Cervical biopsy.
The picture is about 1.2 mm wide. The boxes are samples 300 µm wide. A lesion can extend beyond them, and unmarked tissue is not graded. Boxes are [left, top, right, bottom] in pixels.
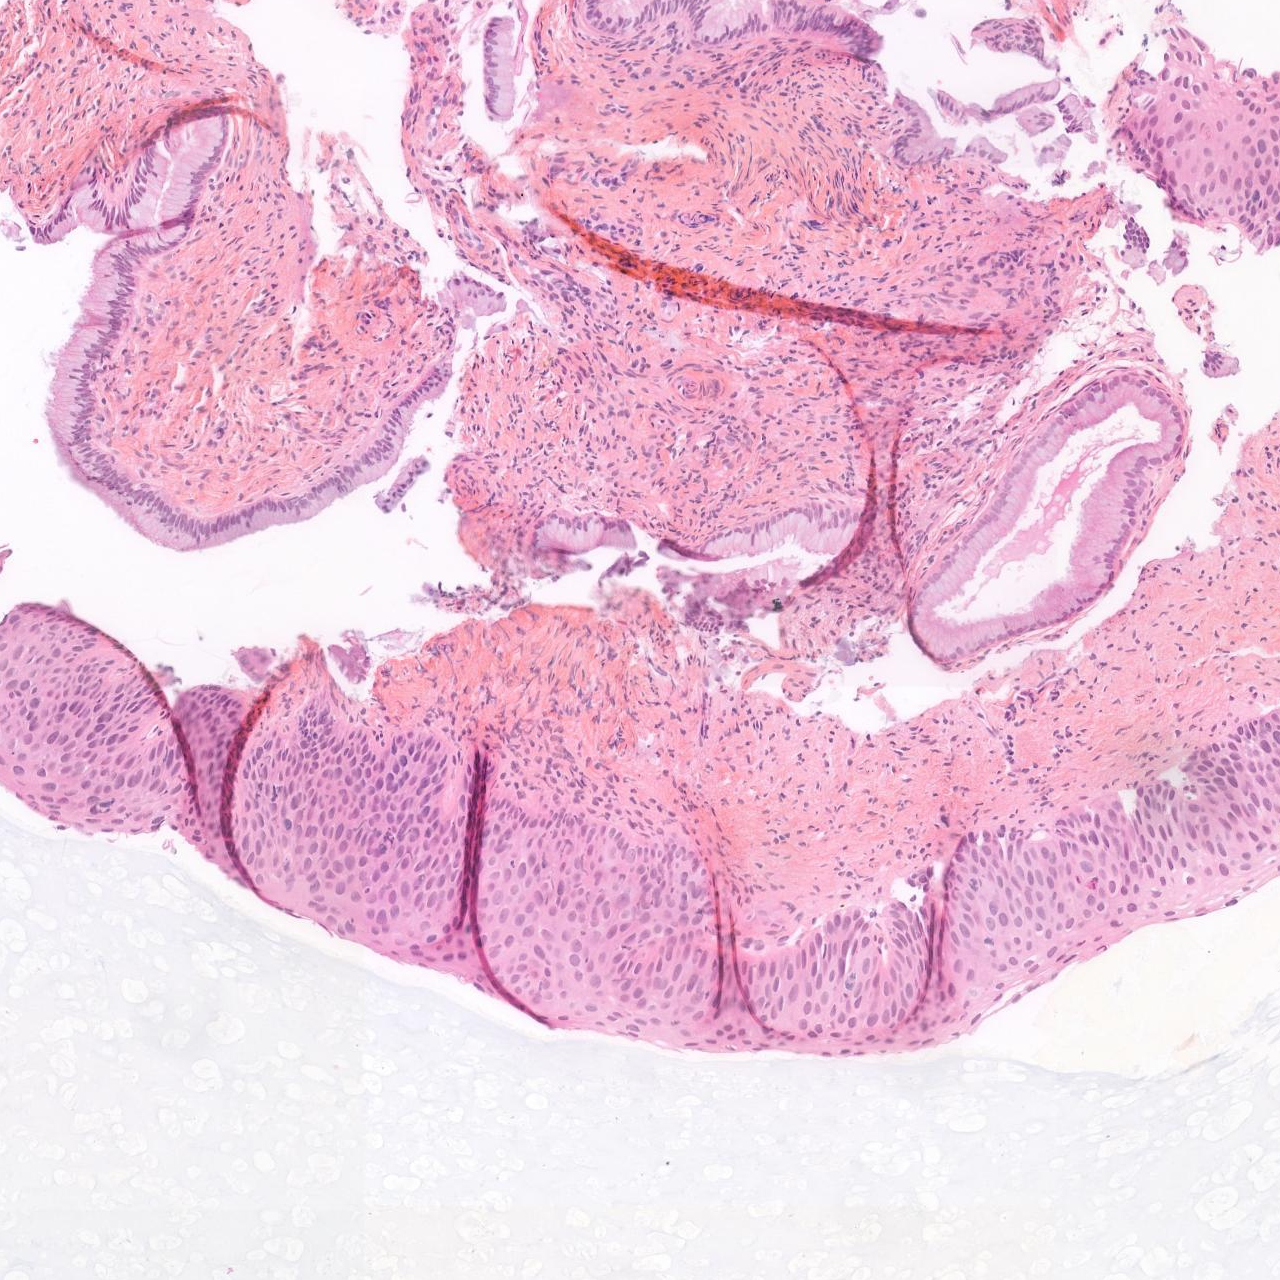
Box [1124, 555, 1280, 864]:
High-grade squamous intraepithelial lesion.
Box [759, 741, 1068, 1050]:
High-grade squamous intraepithelial lesion.
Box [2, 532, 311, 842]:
High-grade squamous intraepithelial lesion.